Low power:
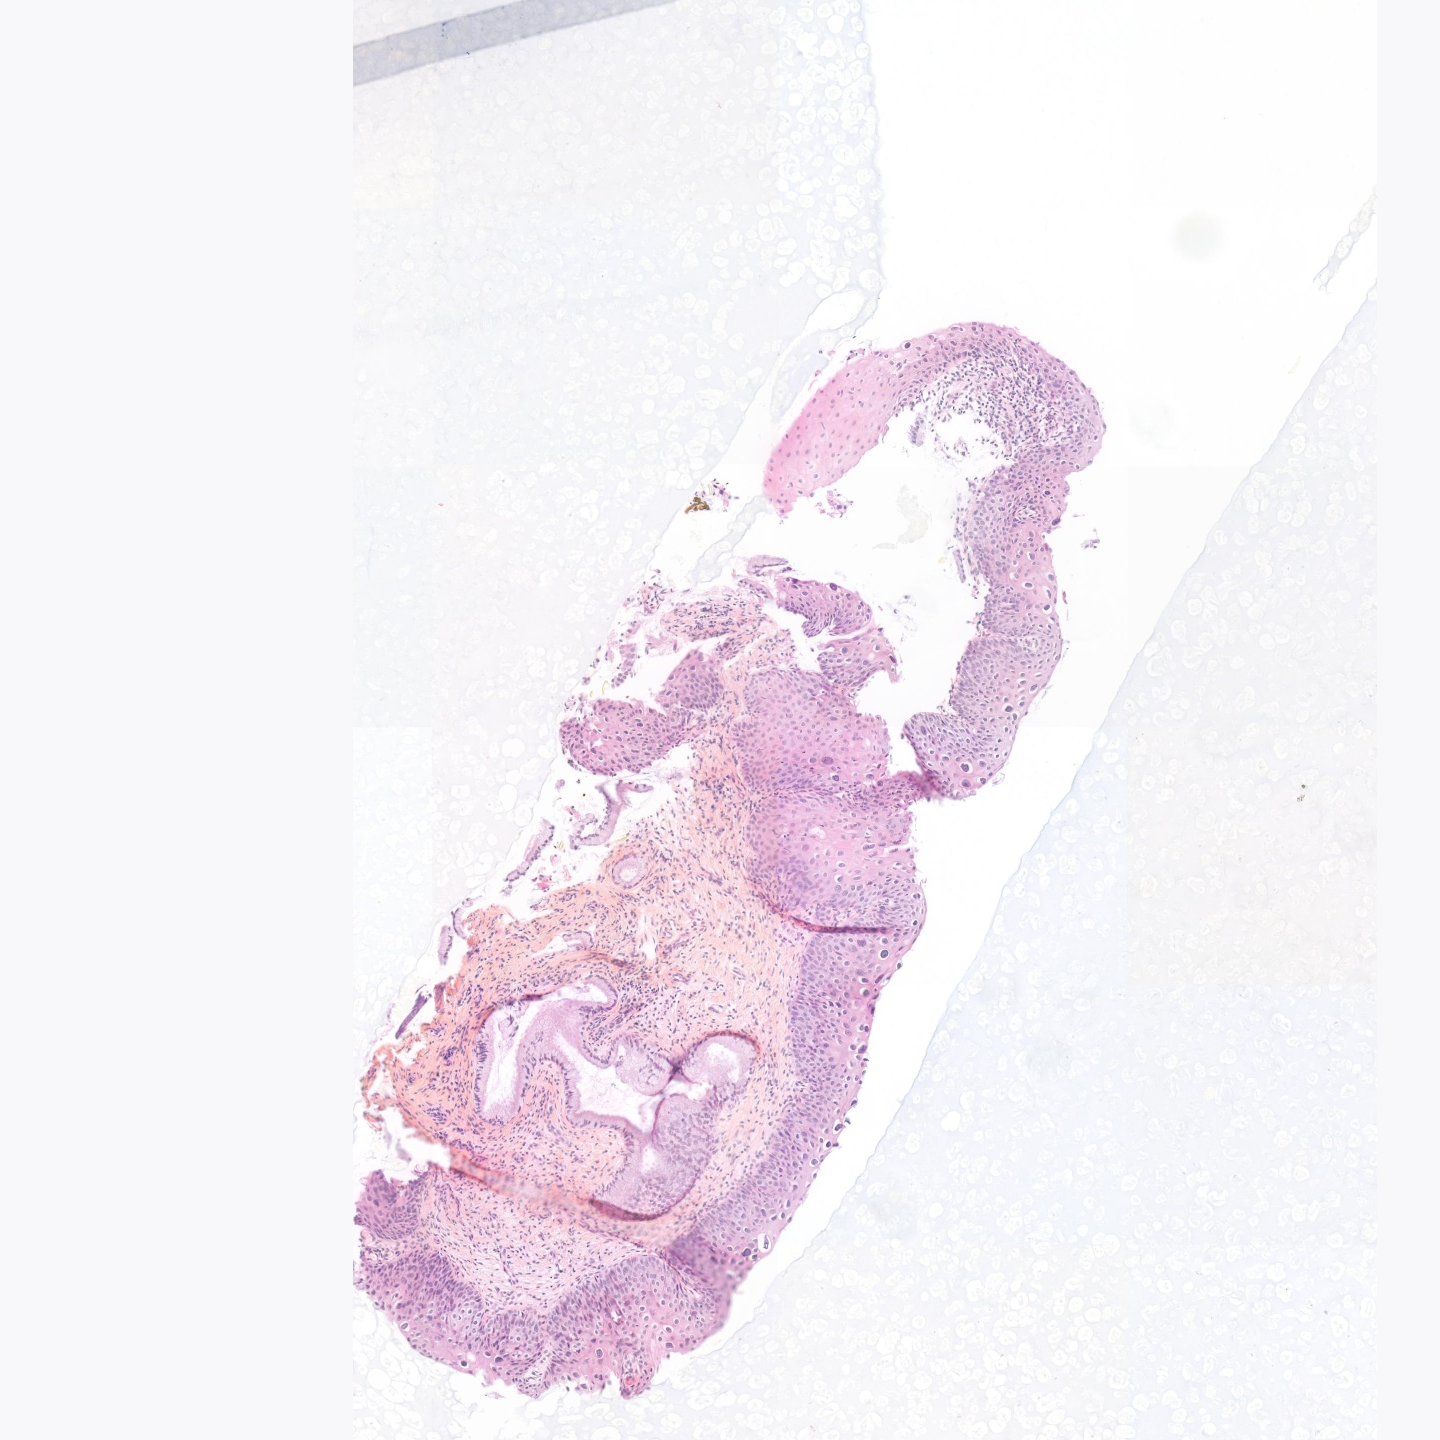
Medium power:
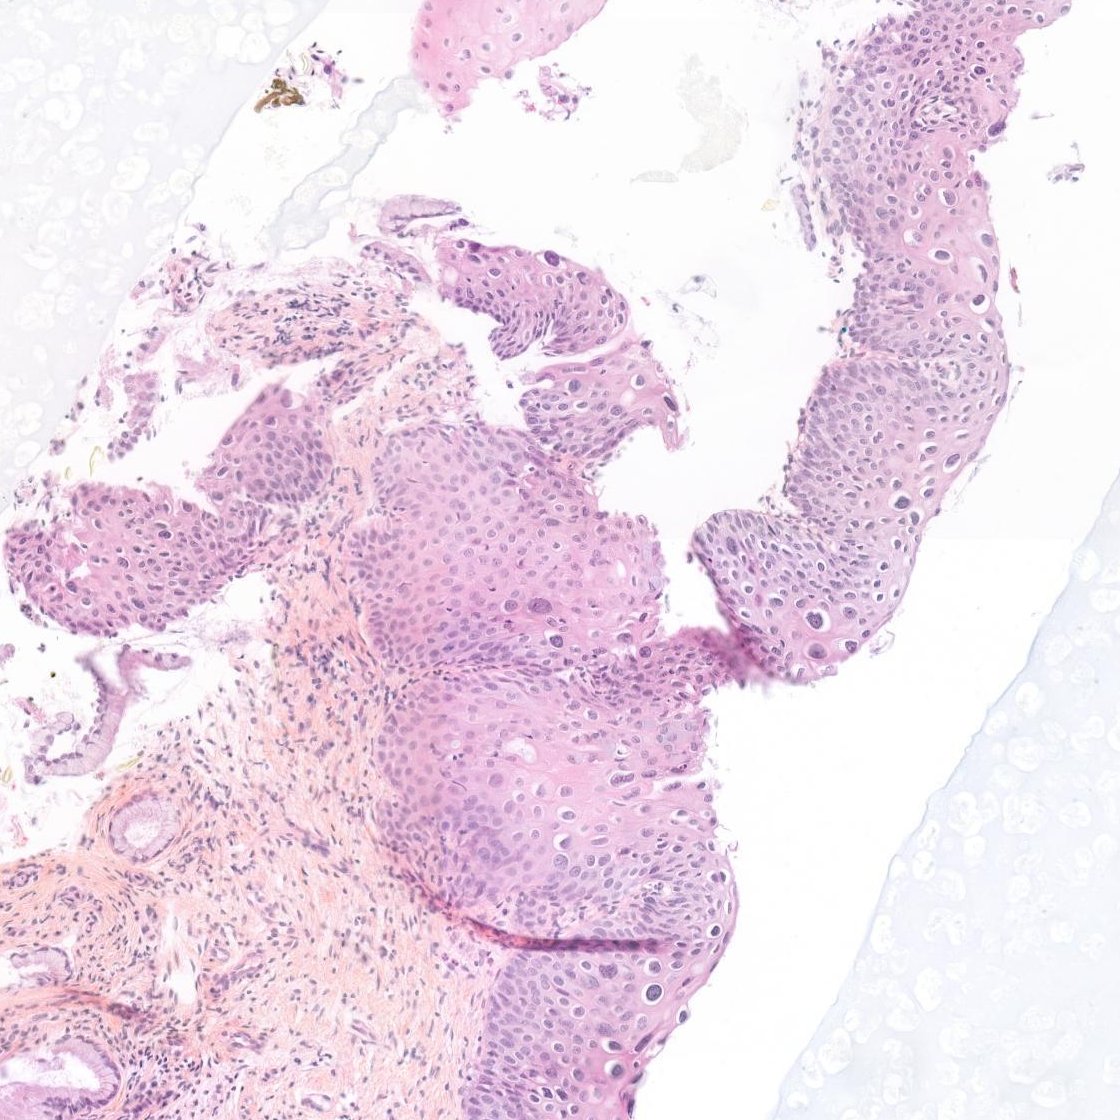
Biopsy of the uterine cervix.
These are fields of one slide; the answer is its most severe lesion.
HSIL (high-grade squamous intraepithelial lesion).